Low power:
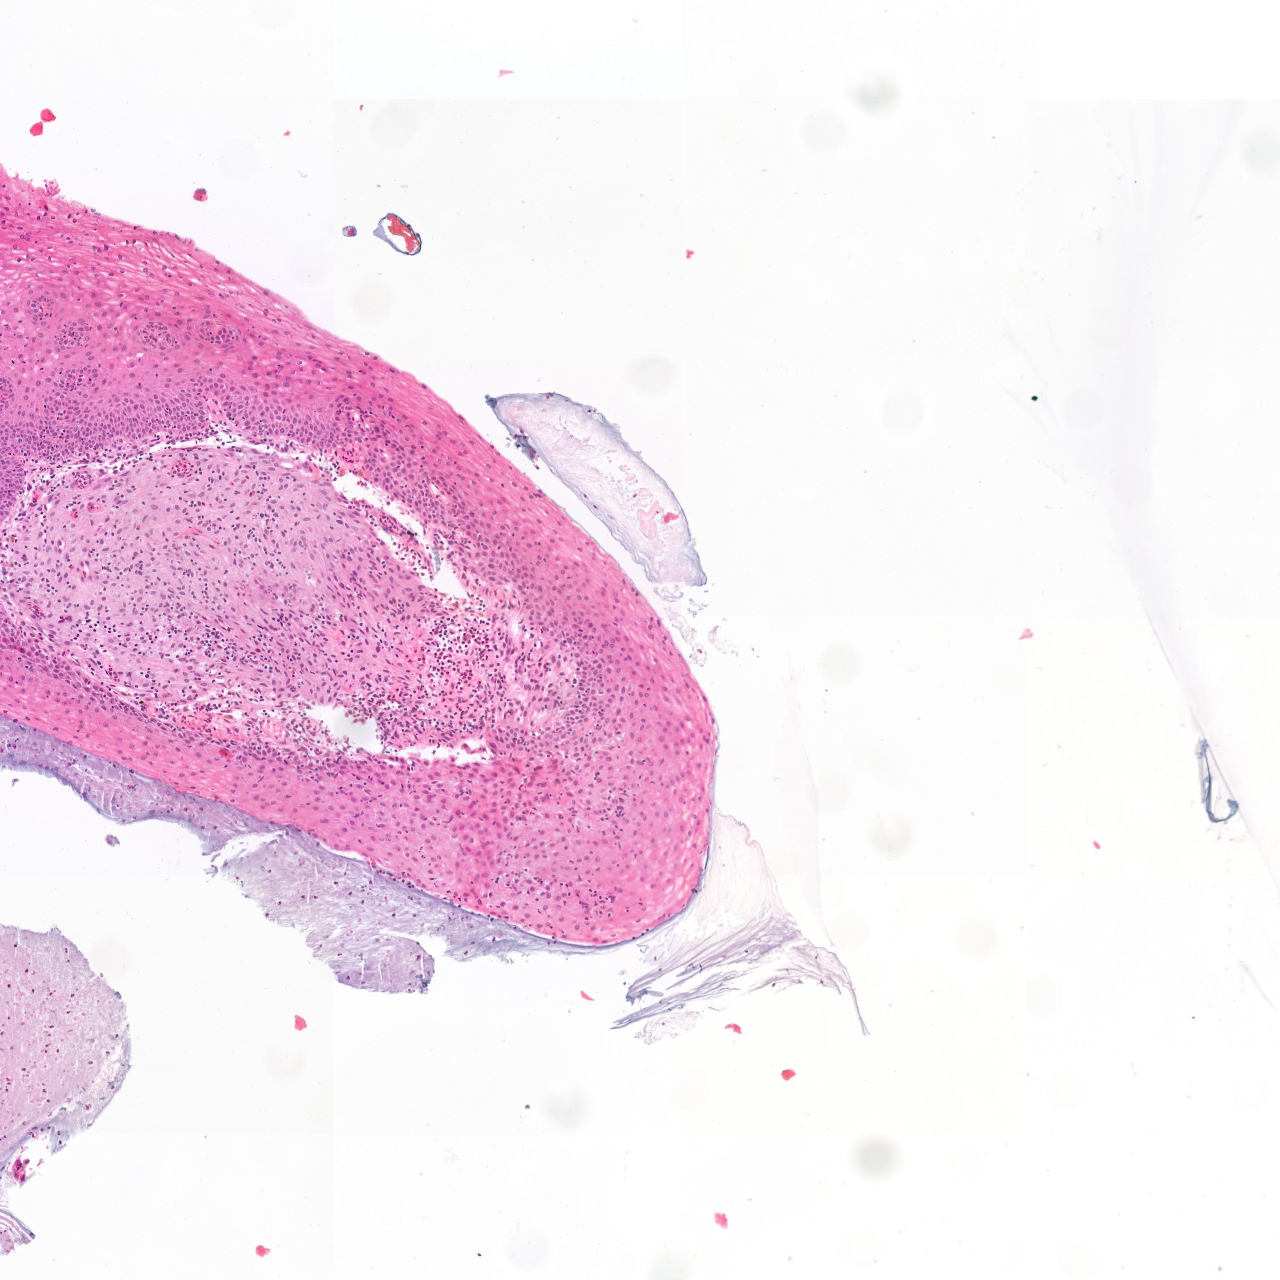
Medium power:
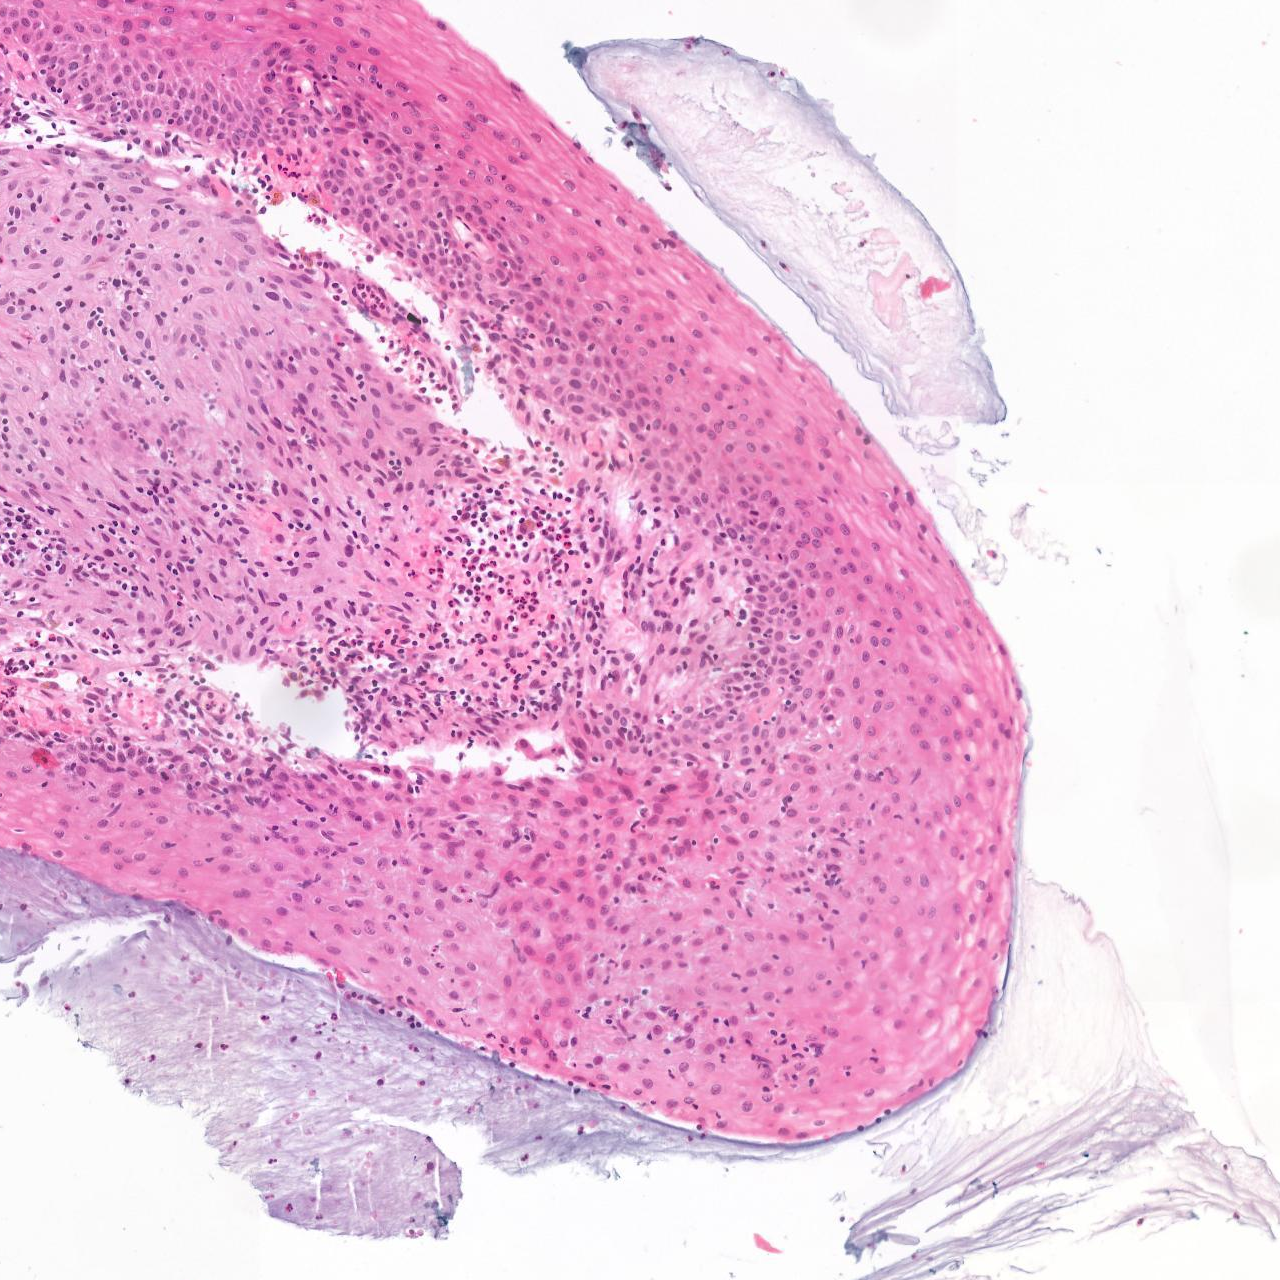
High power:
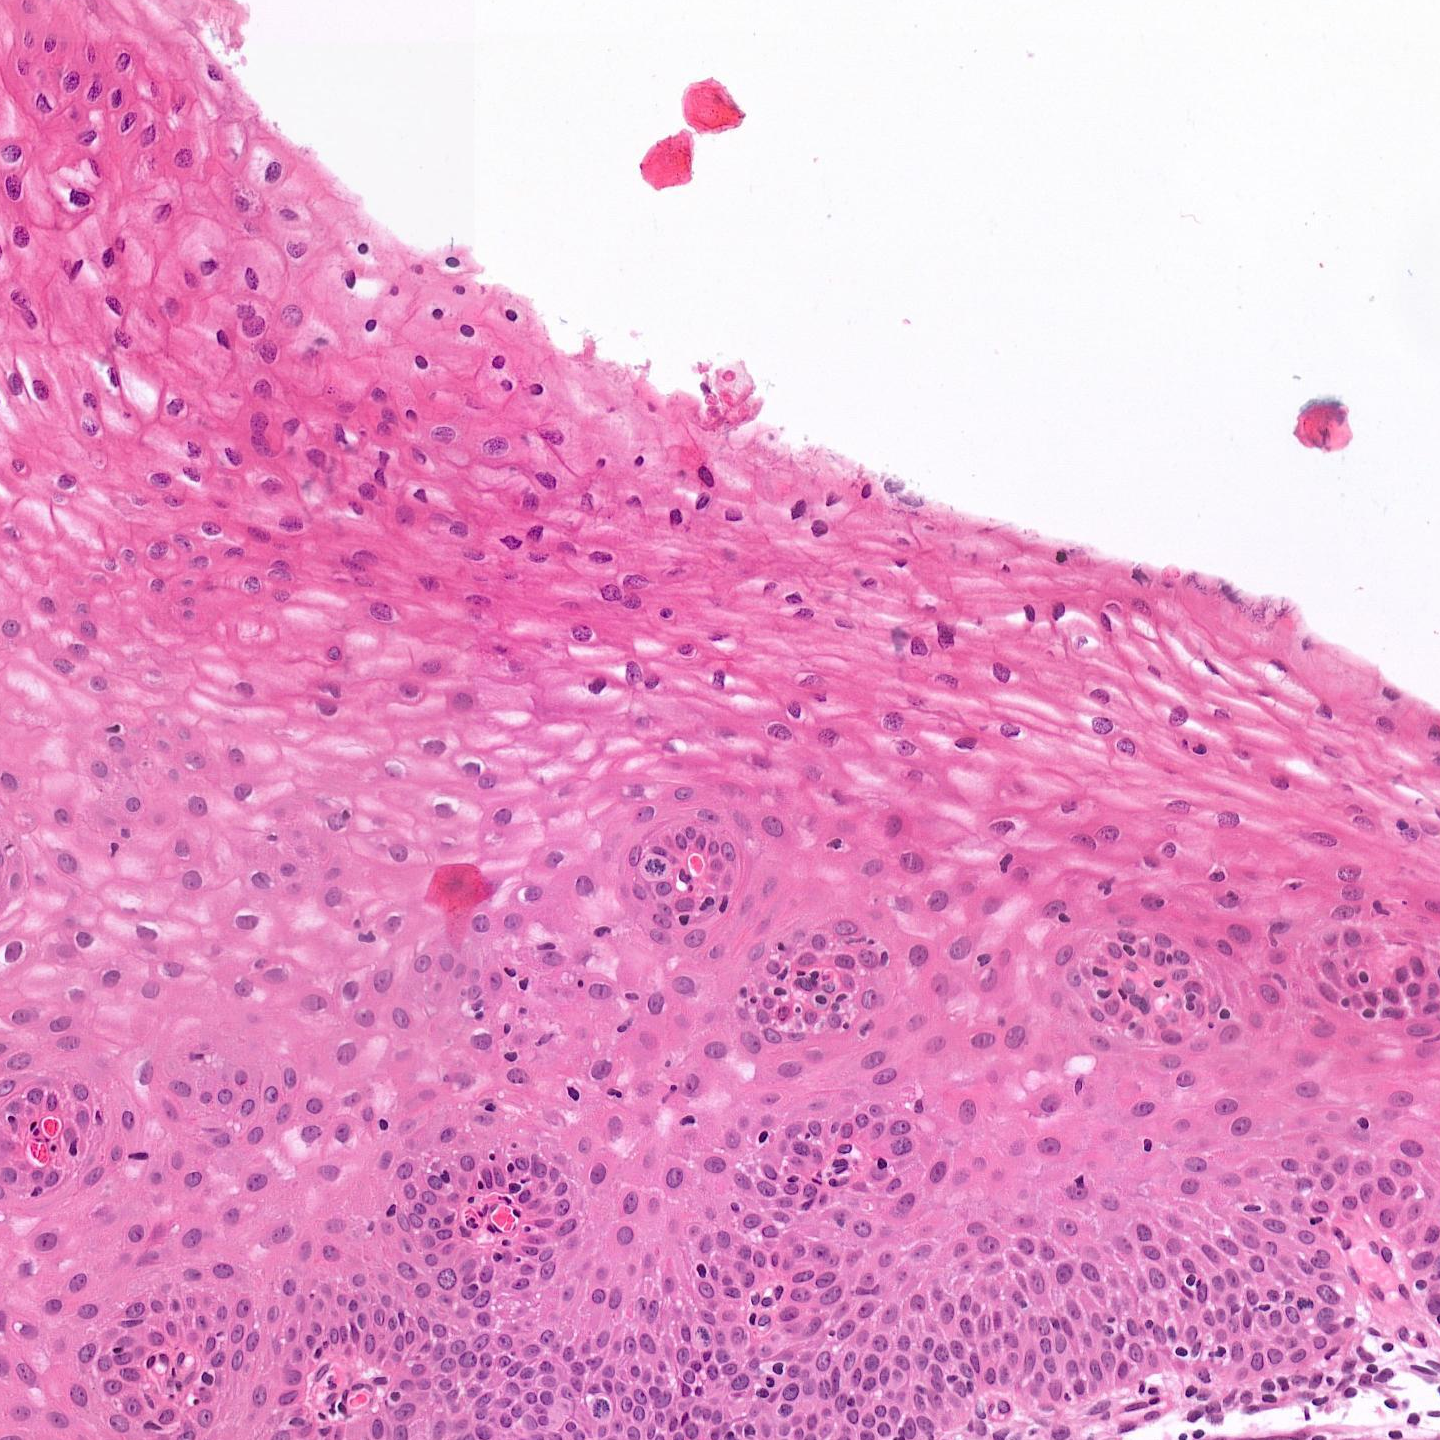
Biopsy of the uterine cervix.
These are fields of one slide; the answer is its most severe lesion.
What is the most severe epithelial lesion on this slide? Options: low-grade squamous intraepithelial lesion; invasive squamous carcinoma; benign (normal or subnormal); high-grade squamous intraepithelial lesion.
Benign (normal or subnormal).